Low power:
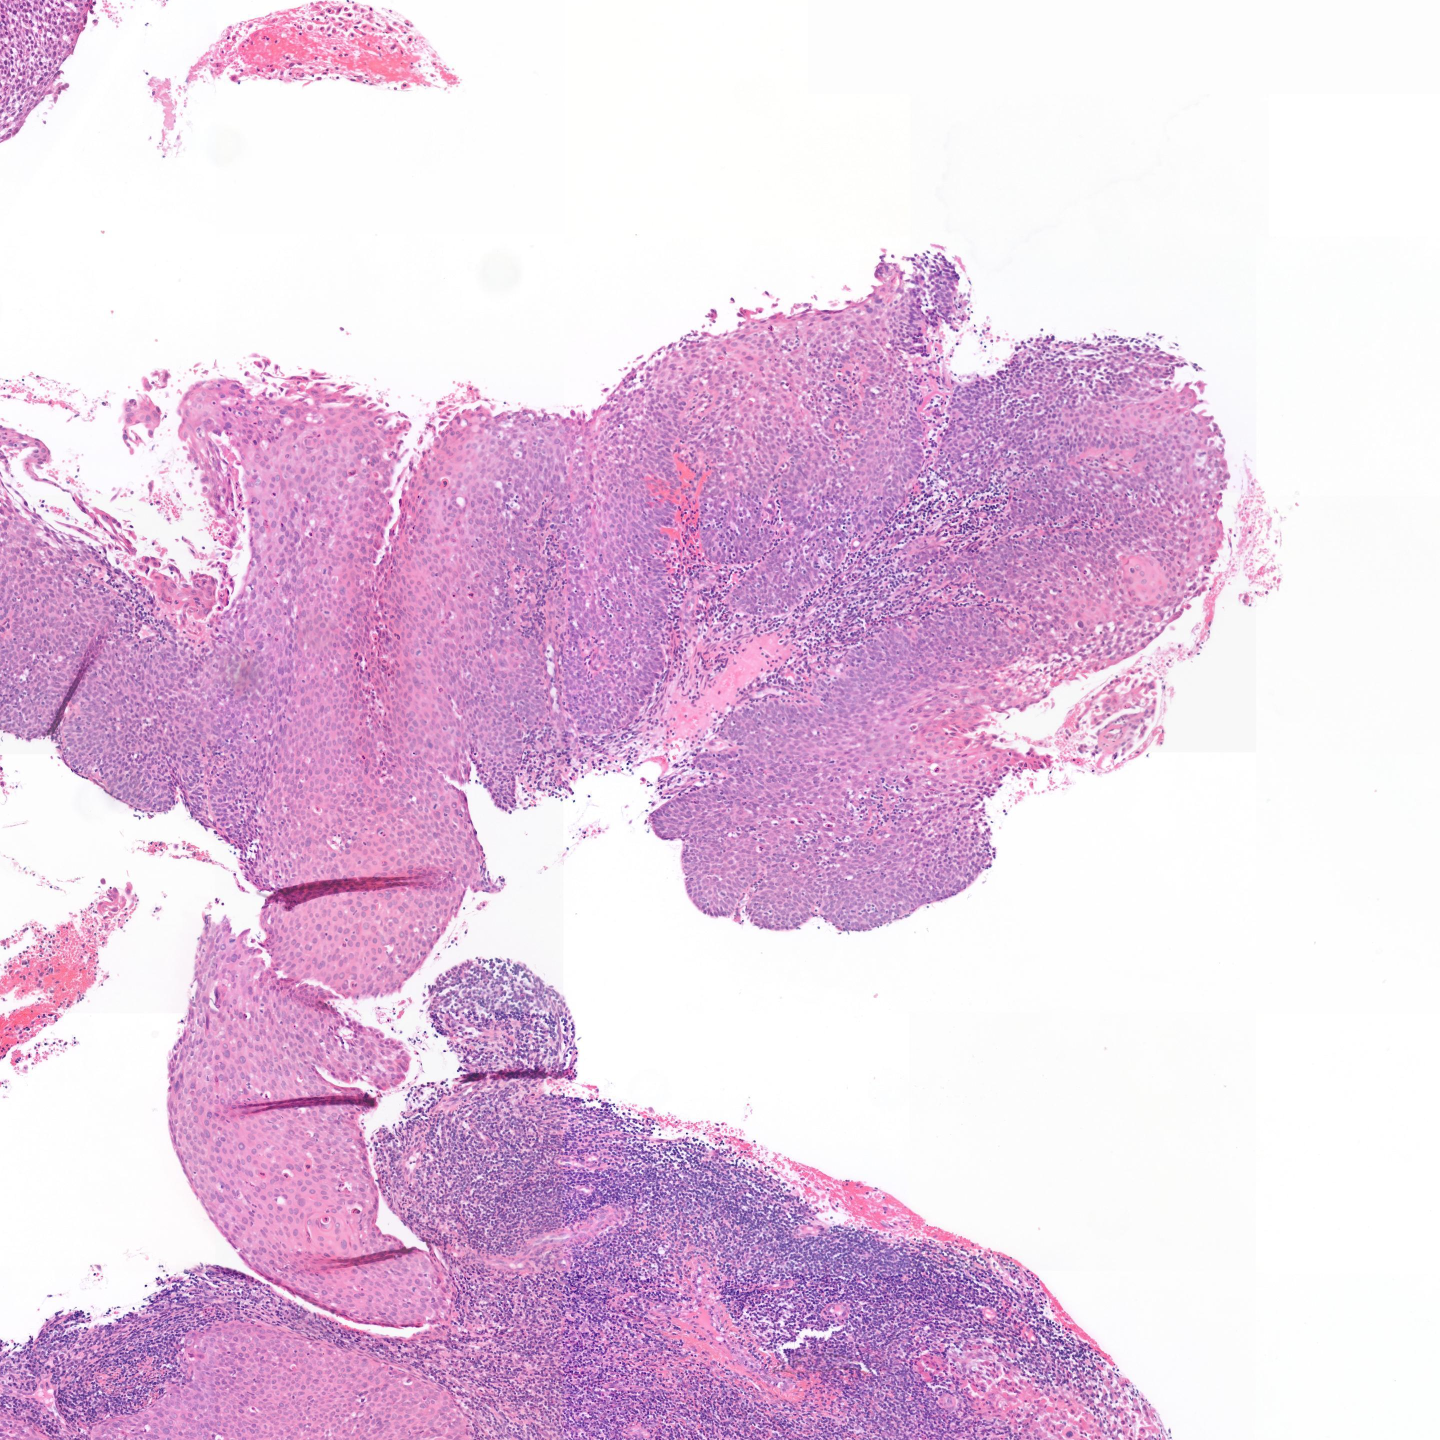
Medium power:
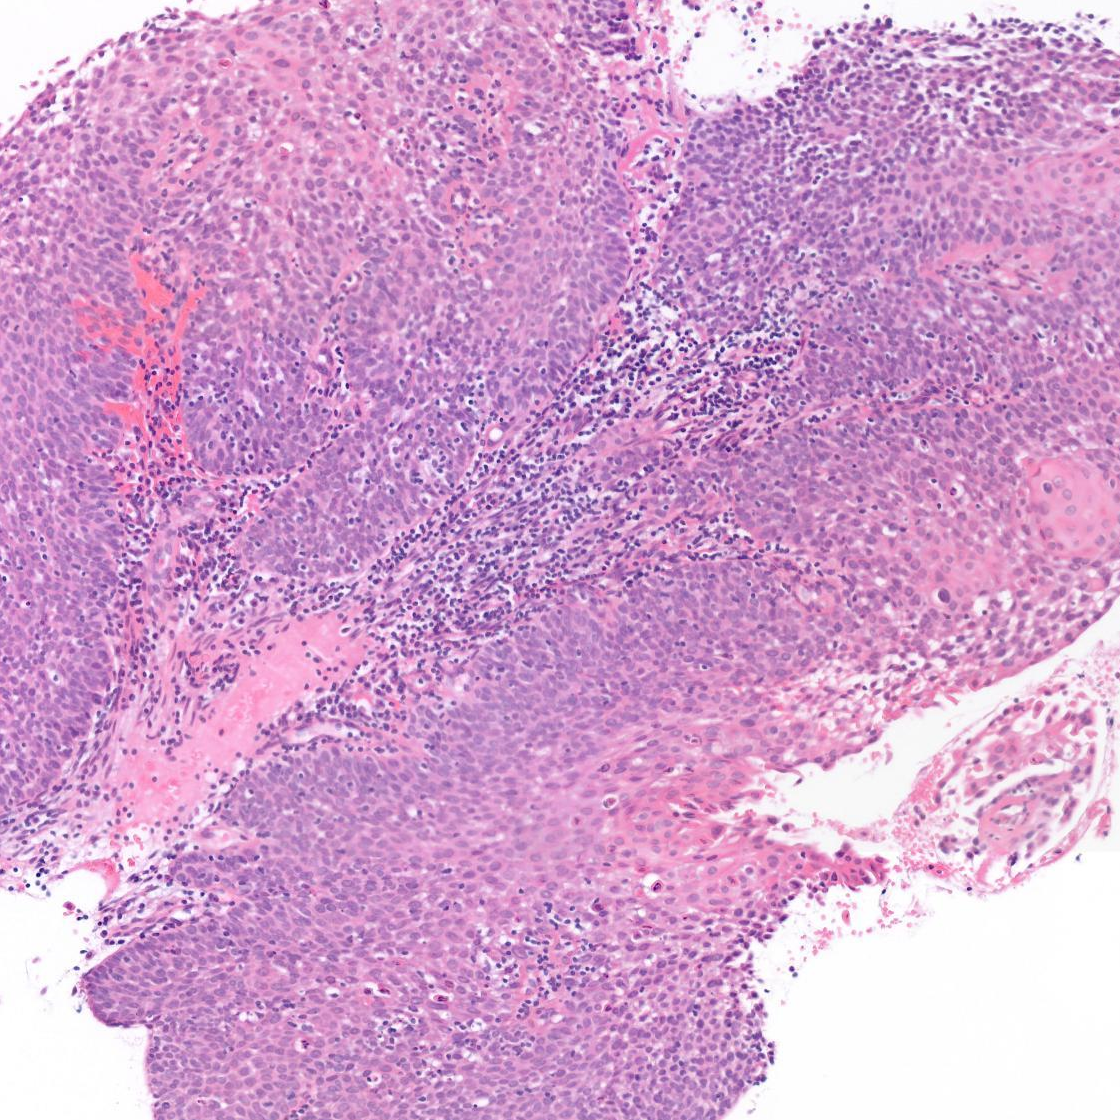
Biopsy of the uterine cervix.
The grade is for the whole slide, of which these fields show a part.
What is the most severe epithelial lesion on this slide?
Invasive cancer (squamous carcinoma).